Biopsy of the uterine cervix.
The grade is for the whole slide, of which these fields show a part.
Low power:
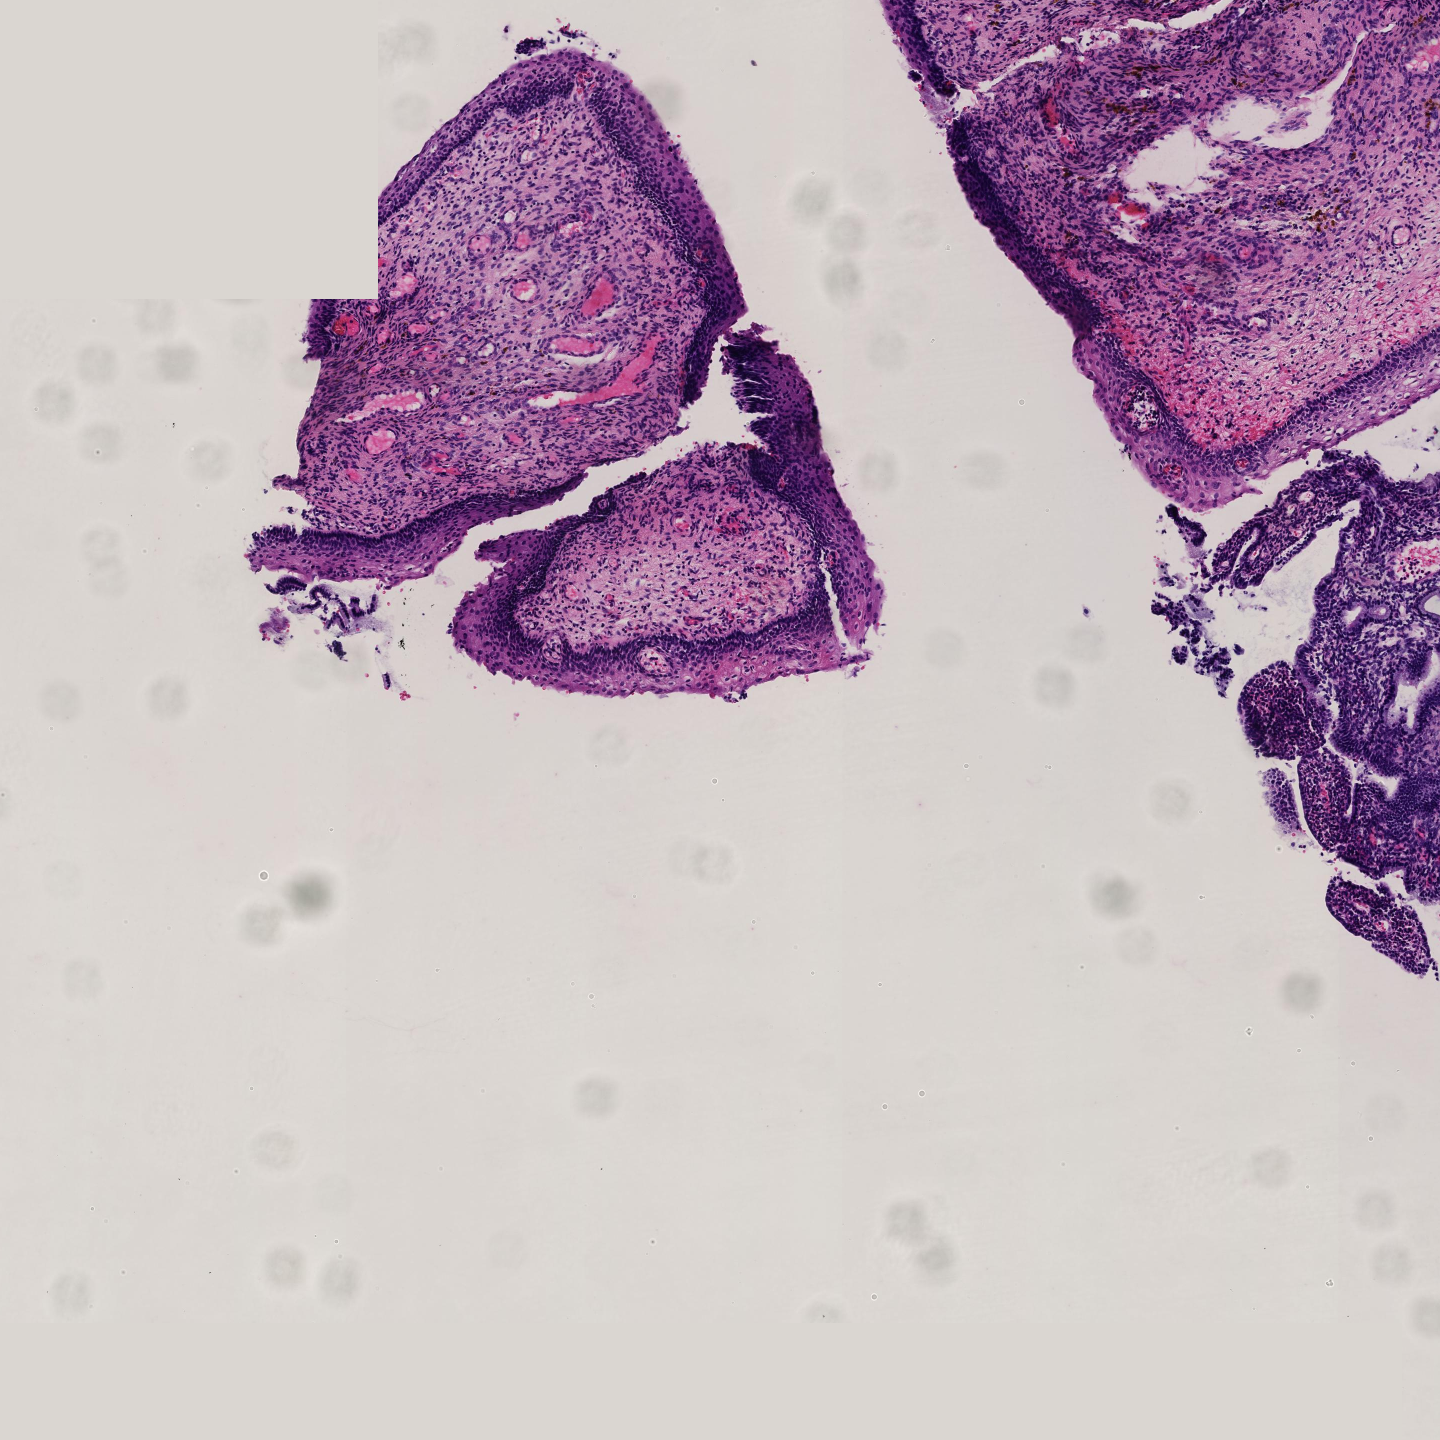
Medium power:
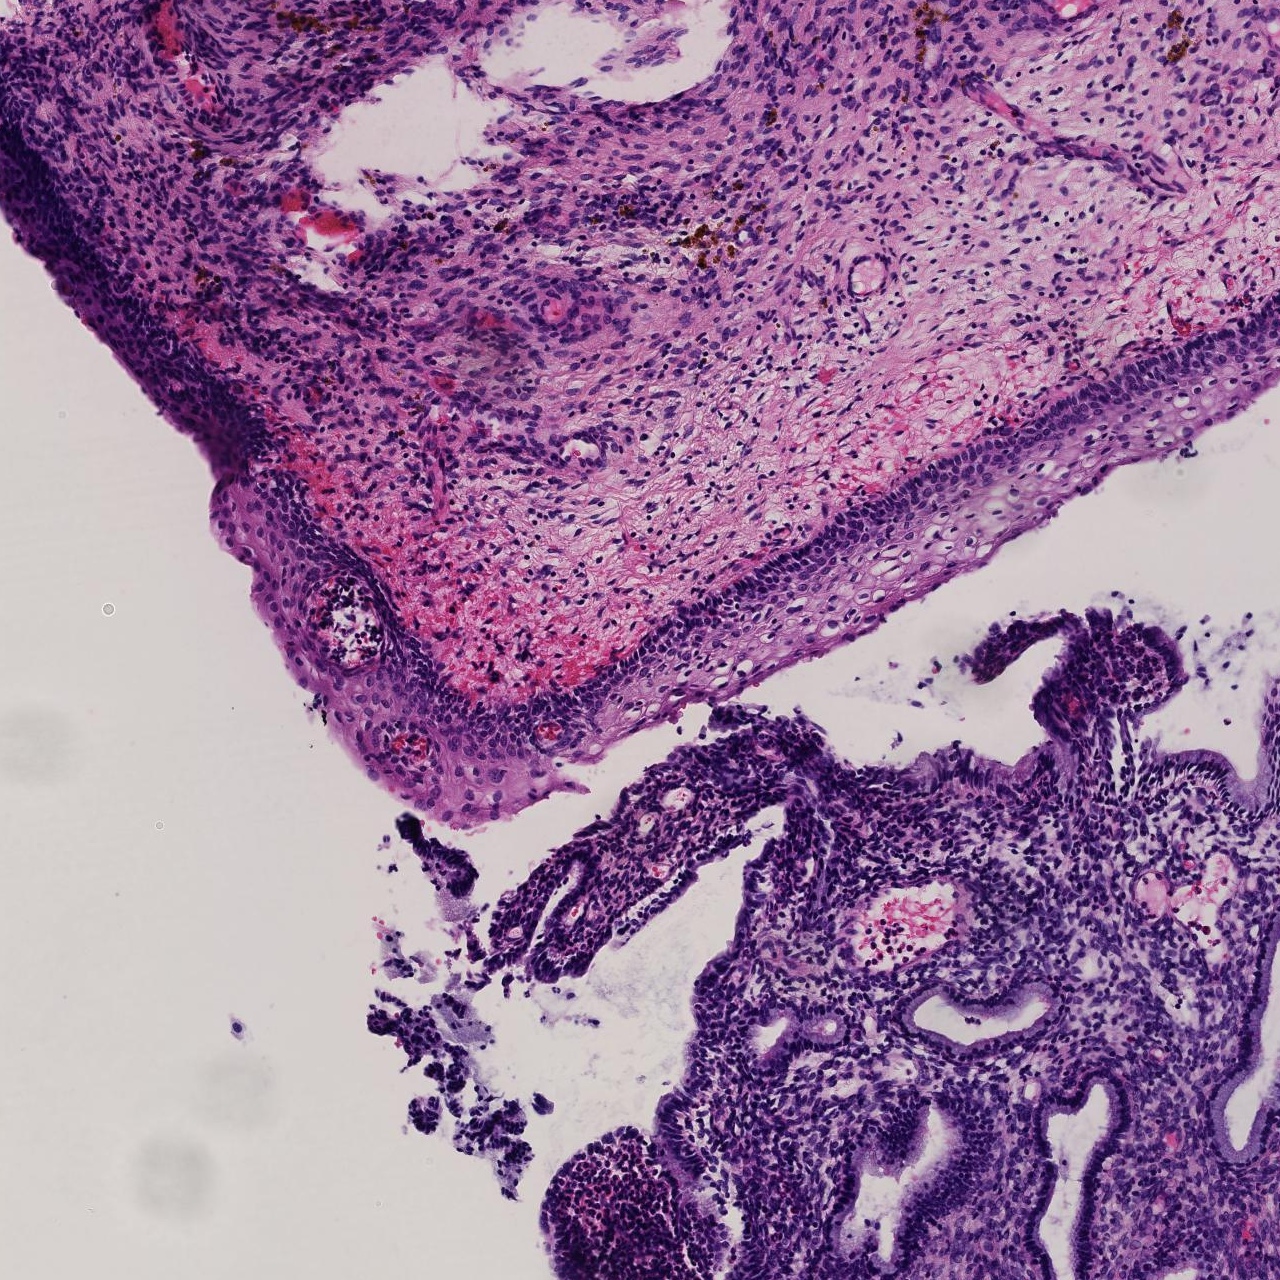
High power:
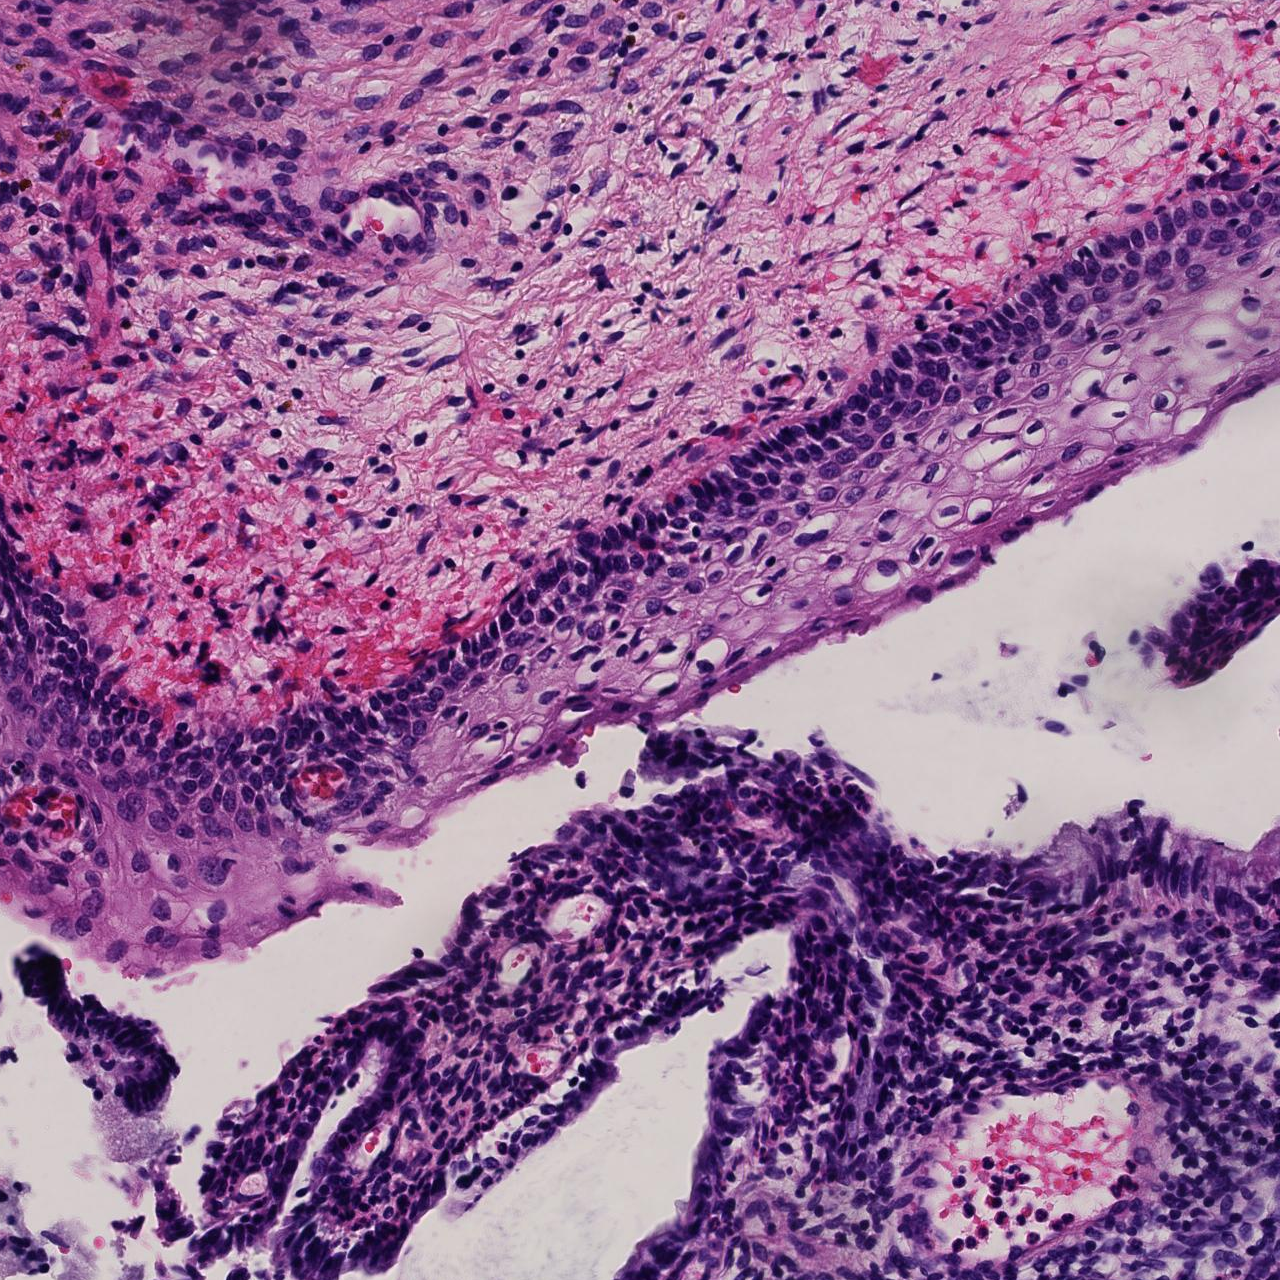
Low-grade squamous intraepithelial lesion.